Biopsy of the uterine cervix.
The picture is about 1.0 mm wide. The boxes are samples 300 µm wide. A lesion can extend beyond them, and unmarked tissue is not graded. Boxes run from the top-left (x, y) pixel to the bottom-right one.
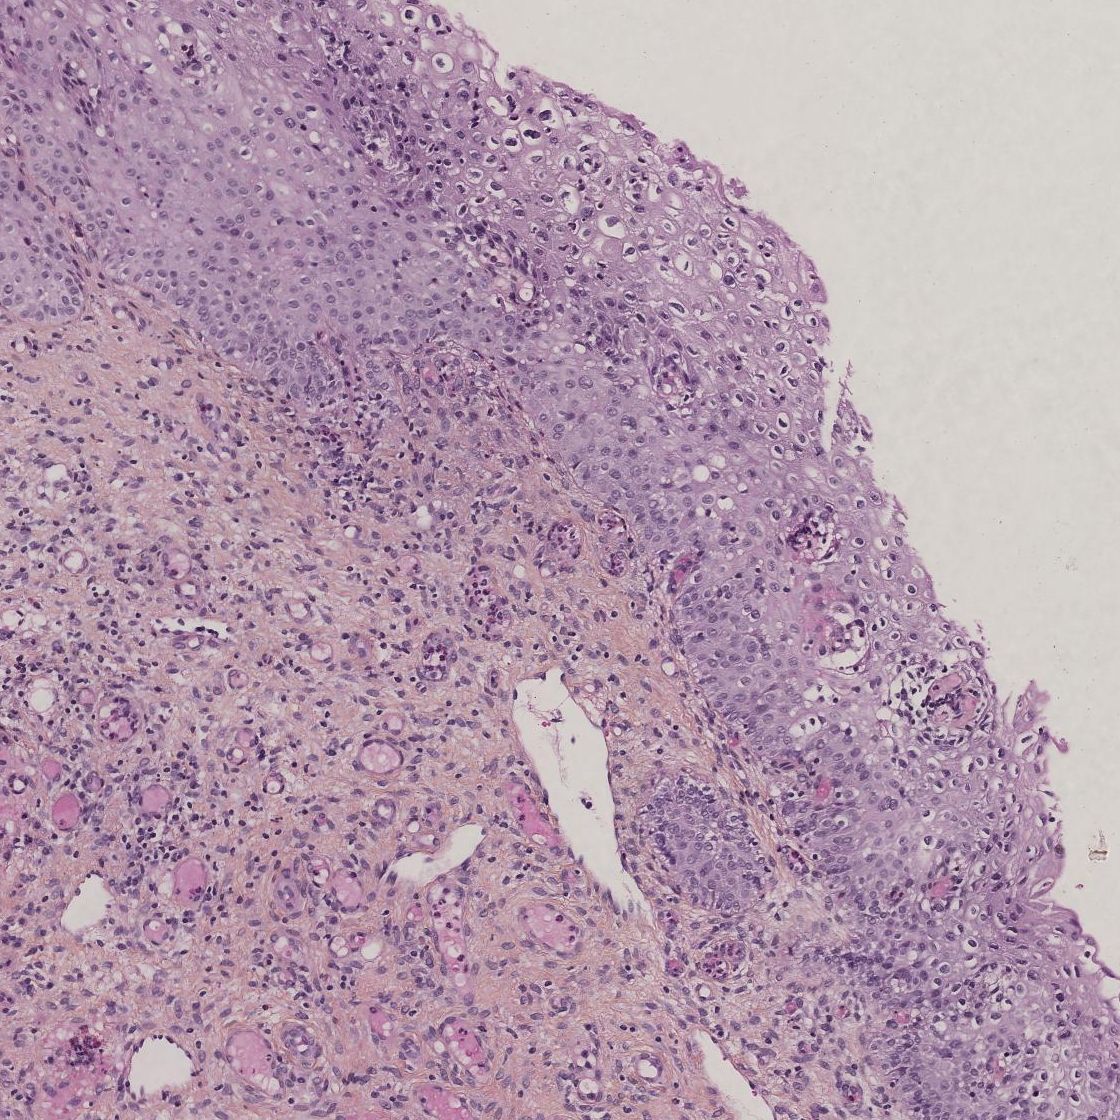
Low-grade squamous intraepithelial lesion: (110, 0) to (441, 229); (437, 171) to (768, 502); (668, 522) to (999, 854)